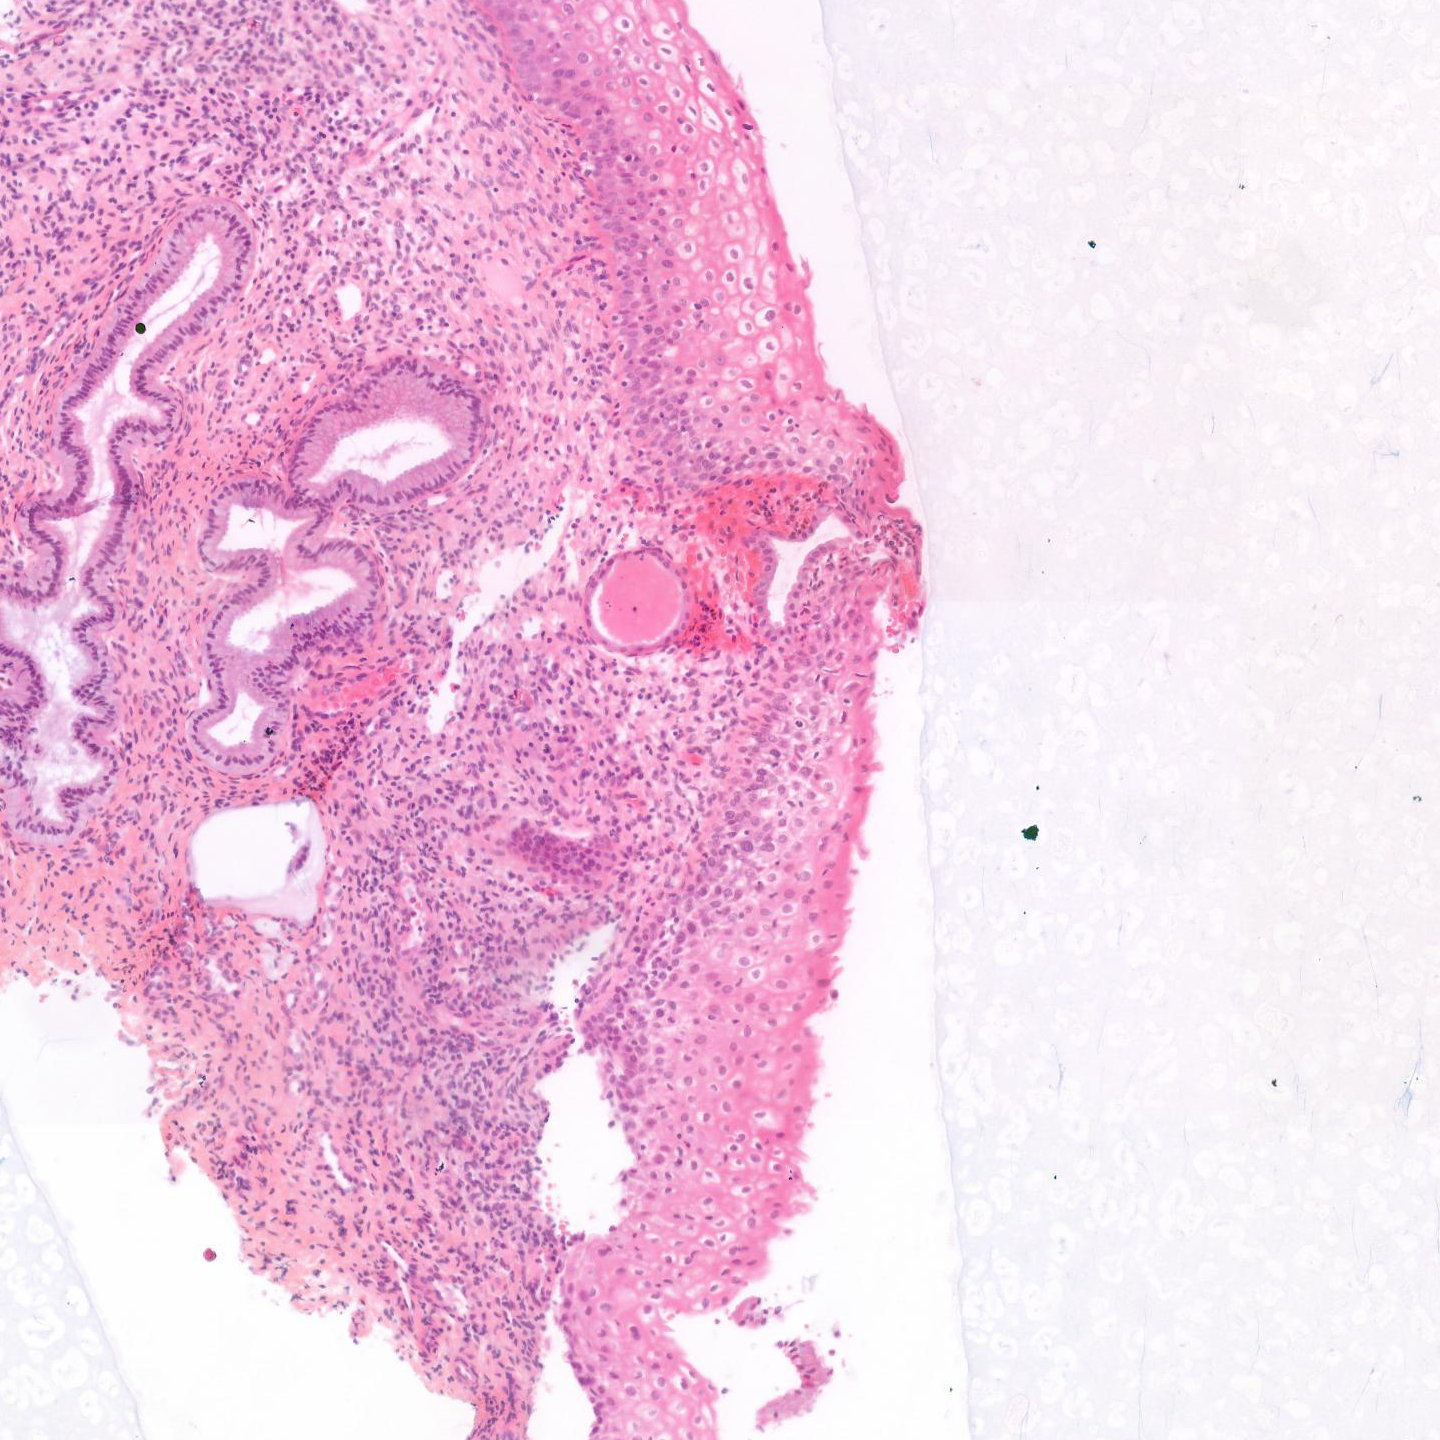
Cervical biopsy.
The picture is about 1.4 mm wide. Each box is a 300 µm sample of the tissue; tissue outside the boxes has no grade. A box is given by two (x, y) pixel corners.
LSIL (low-grade squamous intraepithelial lesion): (599, 775)-(908, 1084)